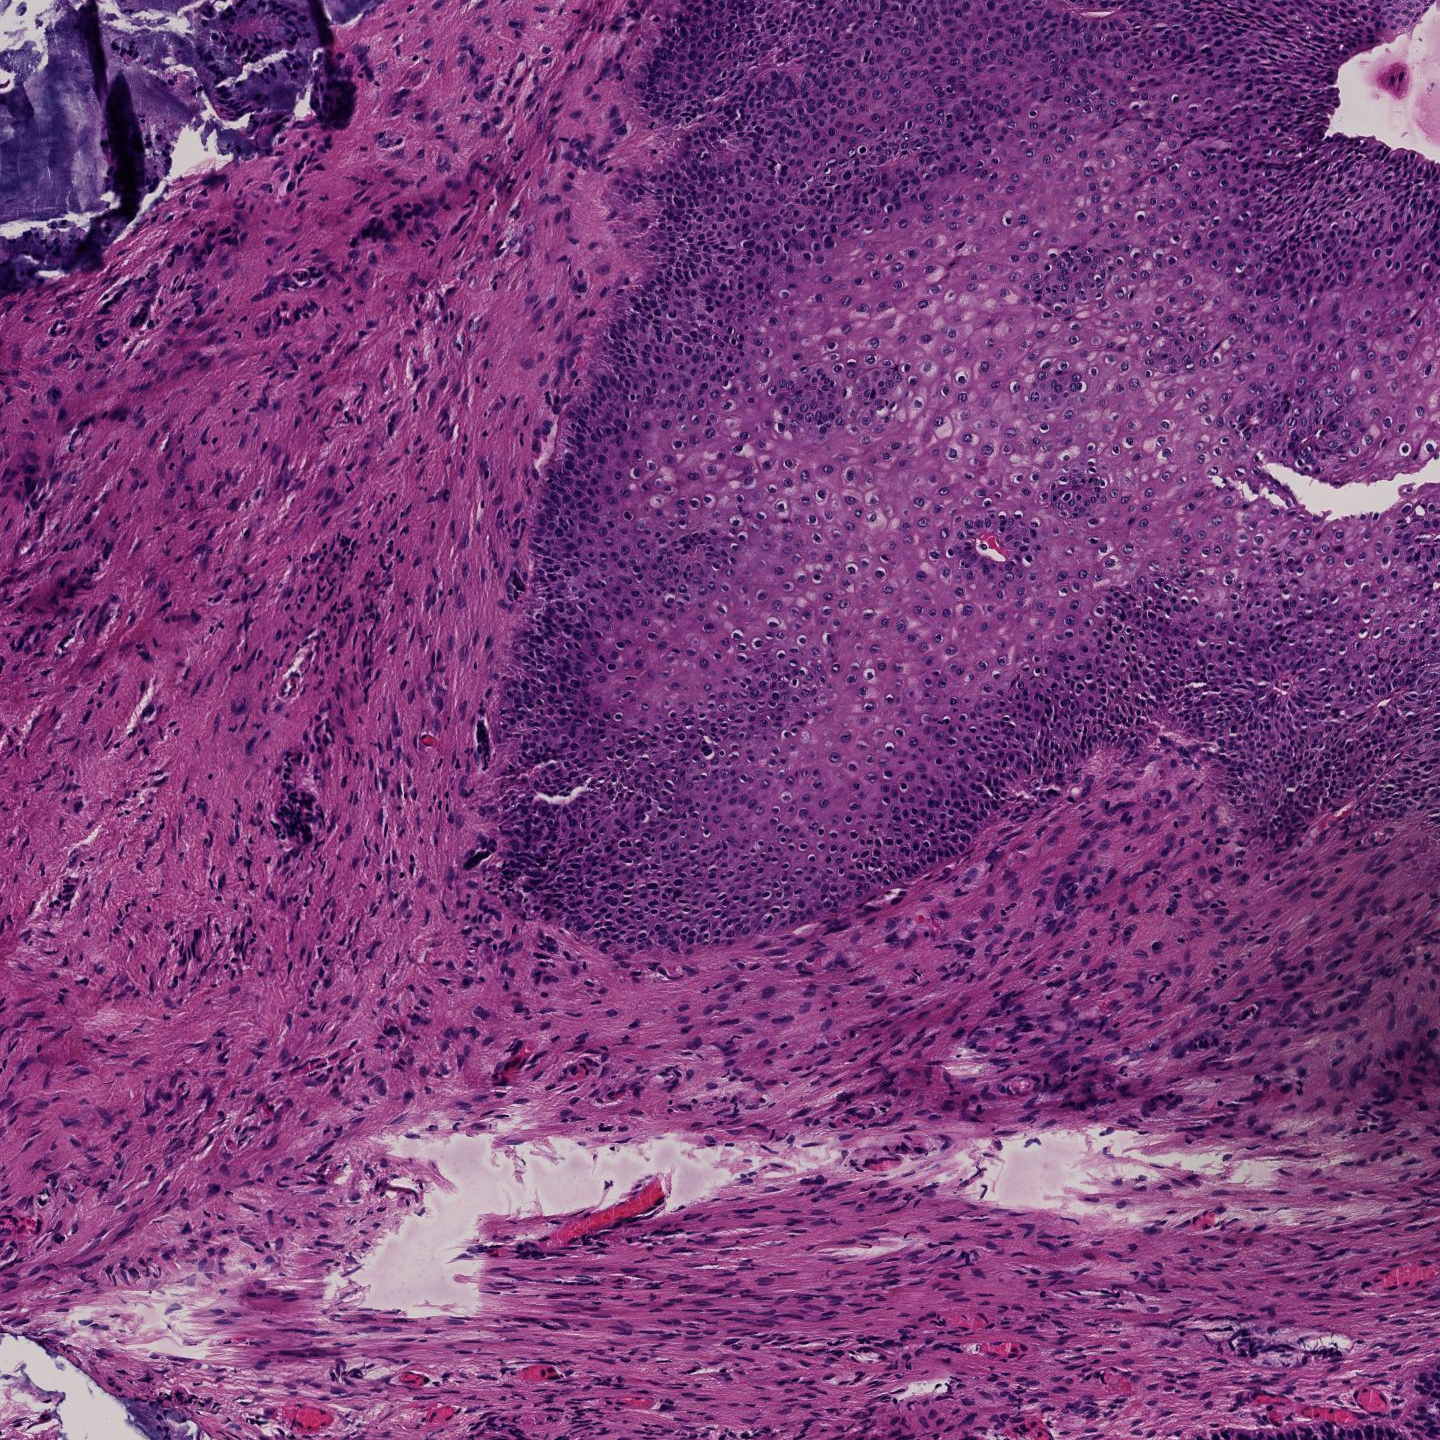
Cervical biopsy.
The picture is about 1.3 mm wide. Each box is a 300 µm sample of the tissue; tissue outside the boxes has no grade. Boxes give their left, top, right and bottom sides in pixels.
Low-grade squamous intraepithelial lesion: left=375, top=312, right=707, bottom=643; left=810, top=663, right=1142, bottom=994